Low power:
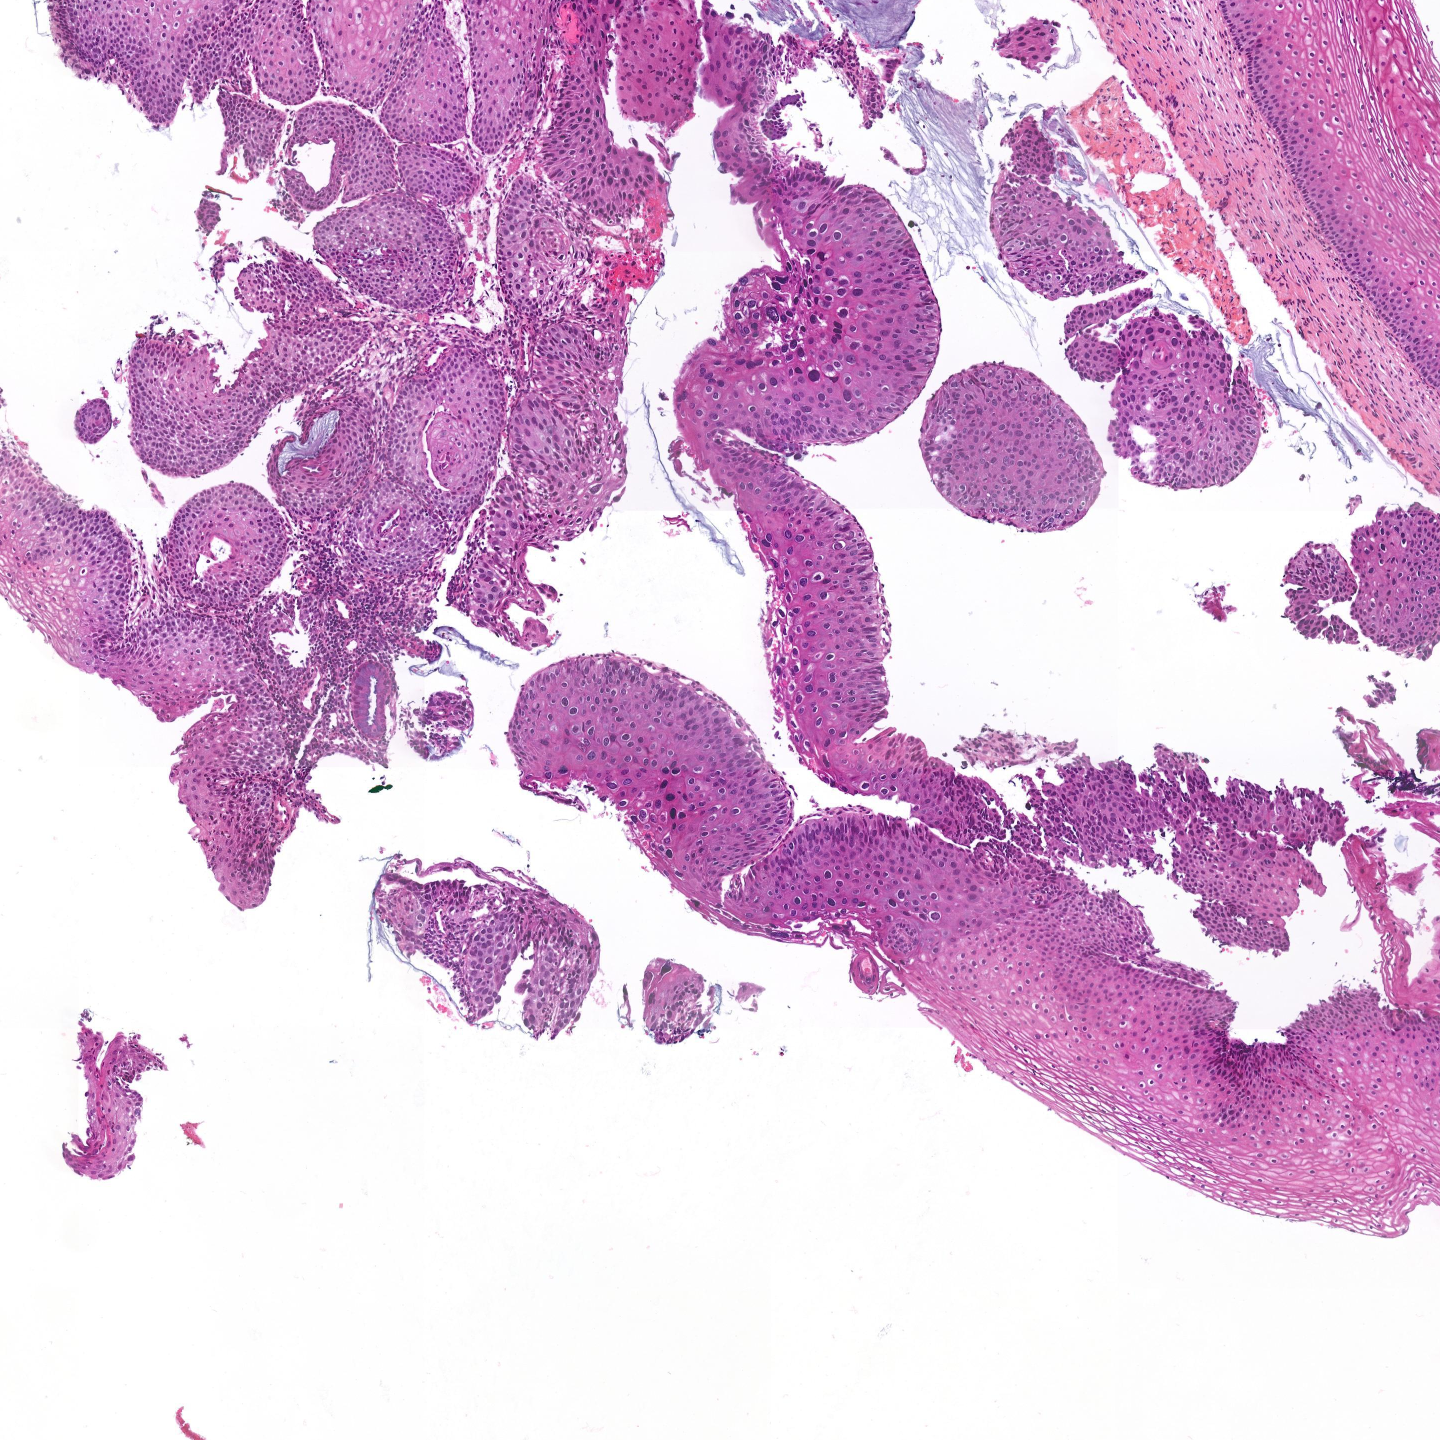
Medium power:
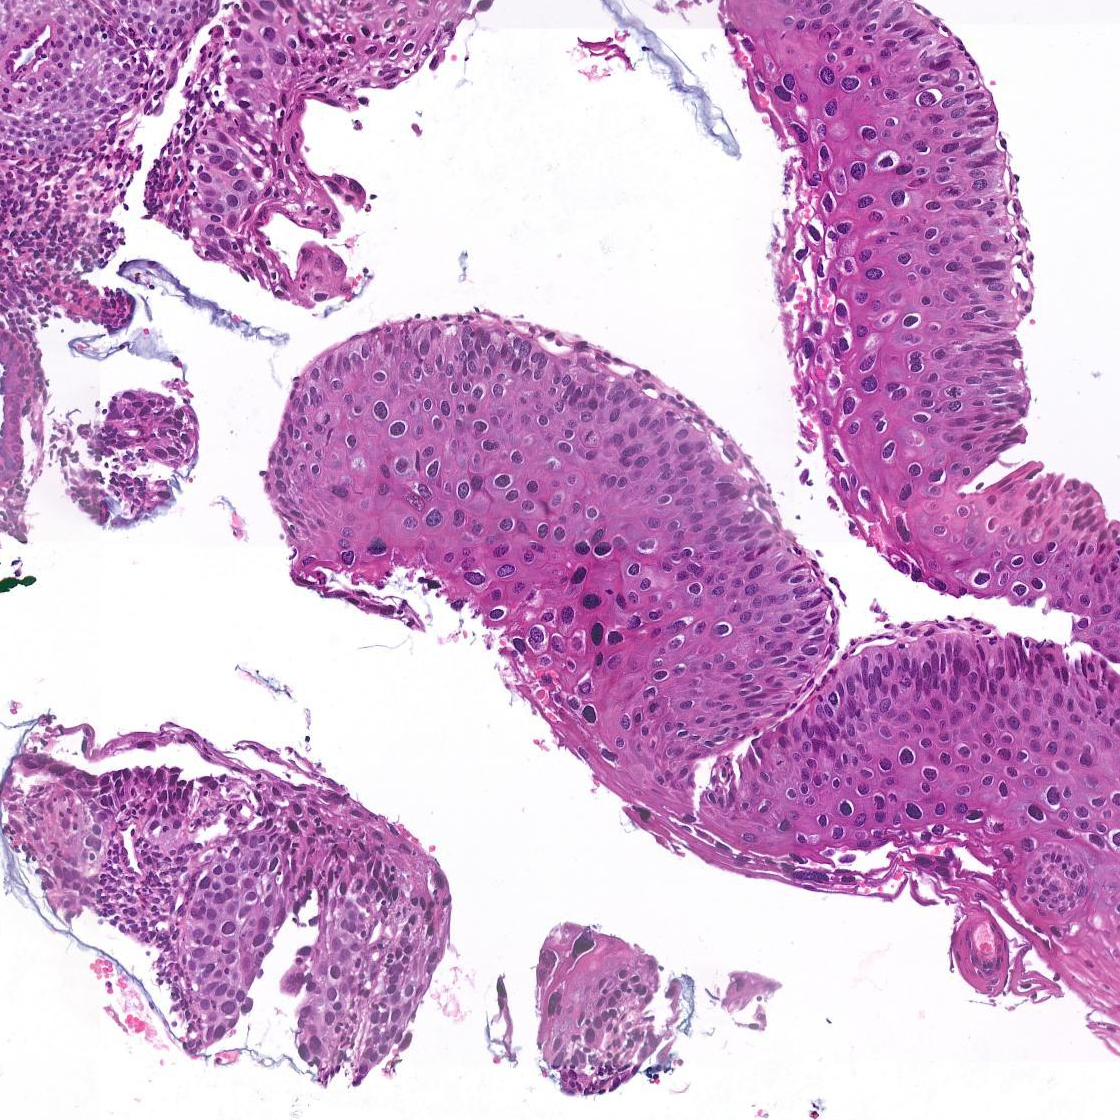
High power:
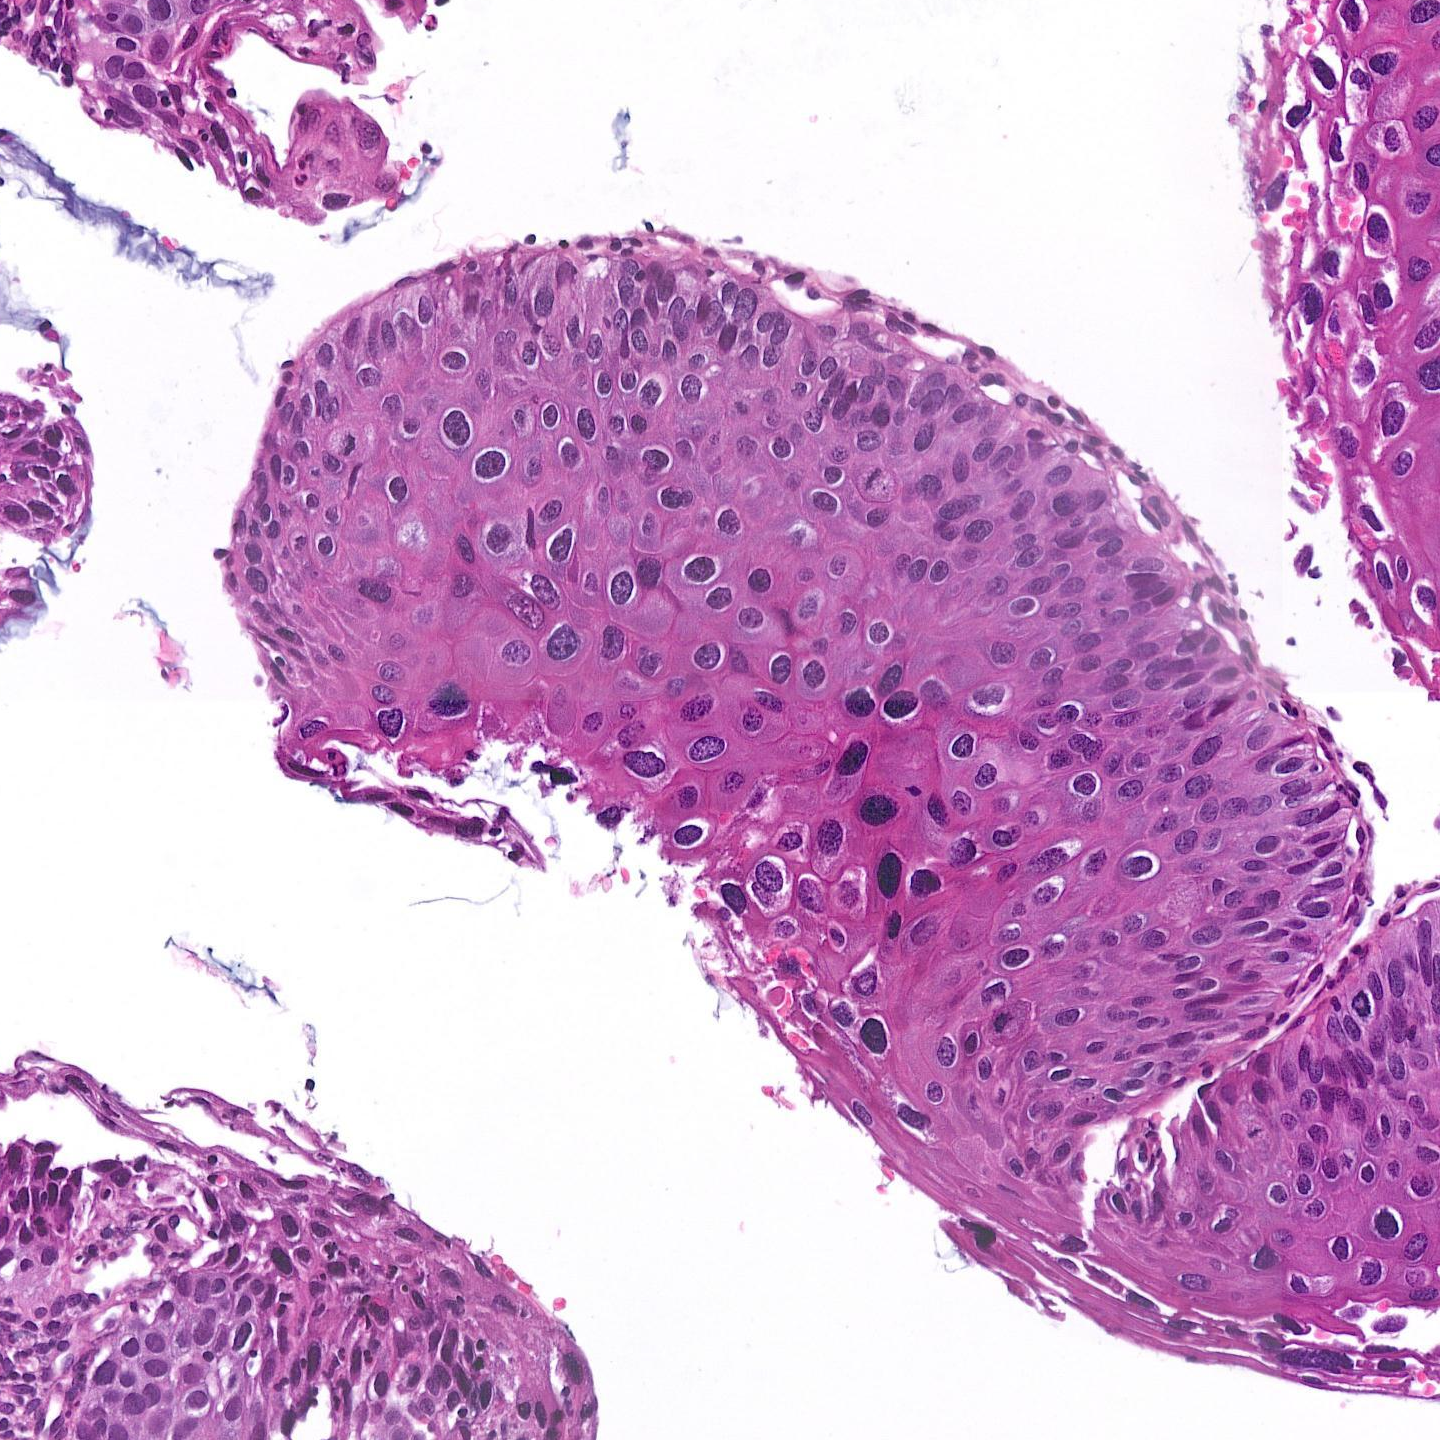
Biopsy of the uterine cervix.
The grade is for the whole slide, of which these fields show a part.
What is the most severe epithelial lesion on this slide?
Slide grade: HSIL (high-grade squamous intraepithelial lesion).